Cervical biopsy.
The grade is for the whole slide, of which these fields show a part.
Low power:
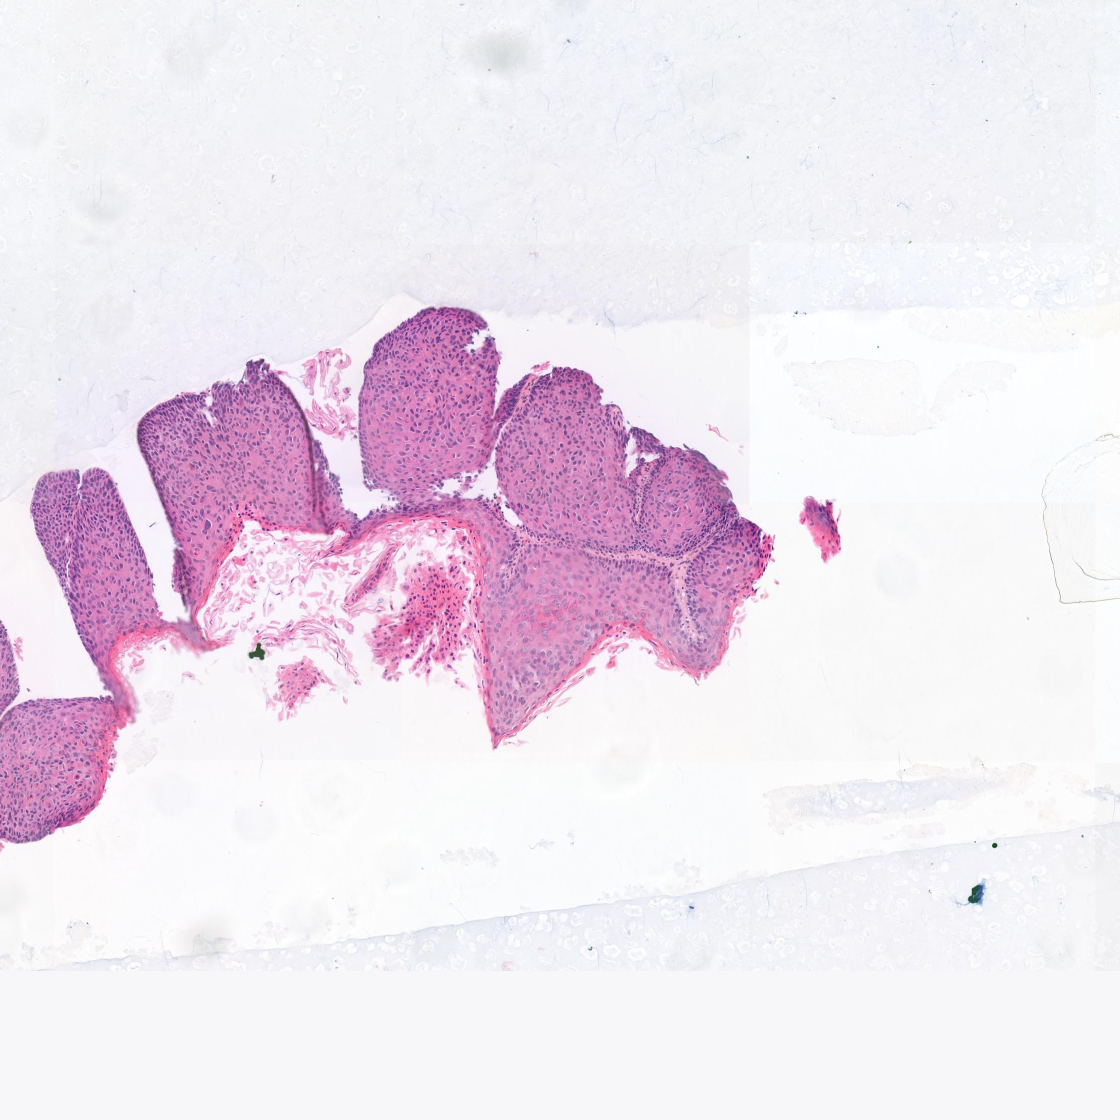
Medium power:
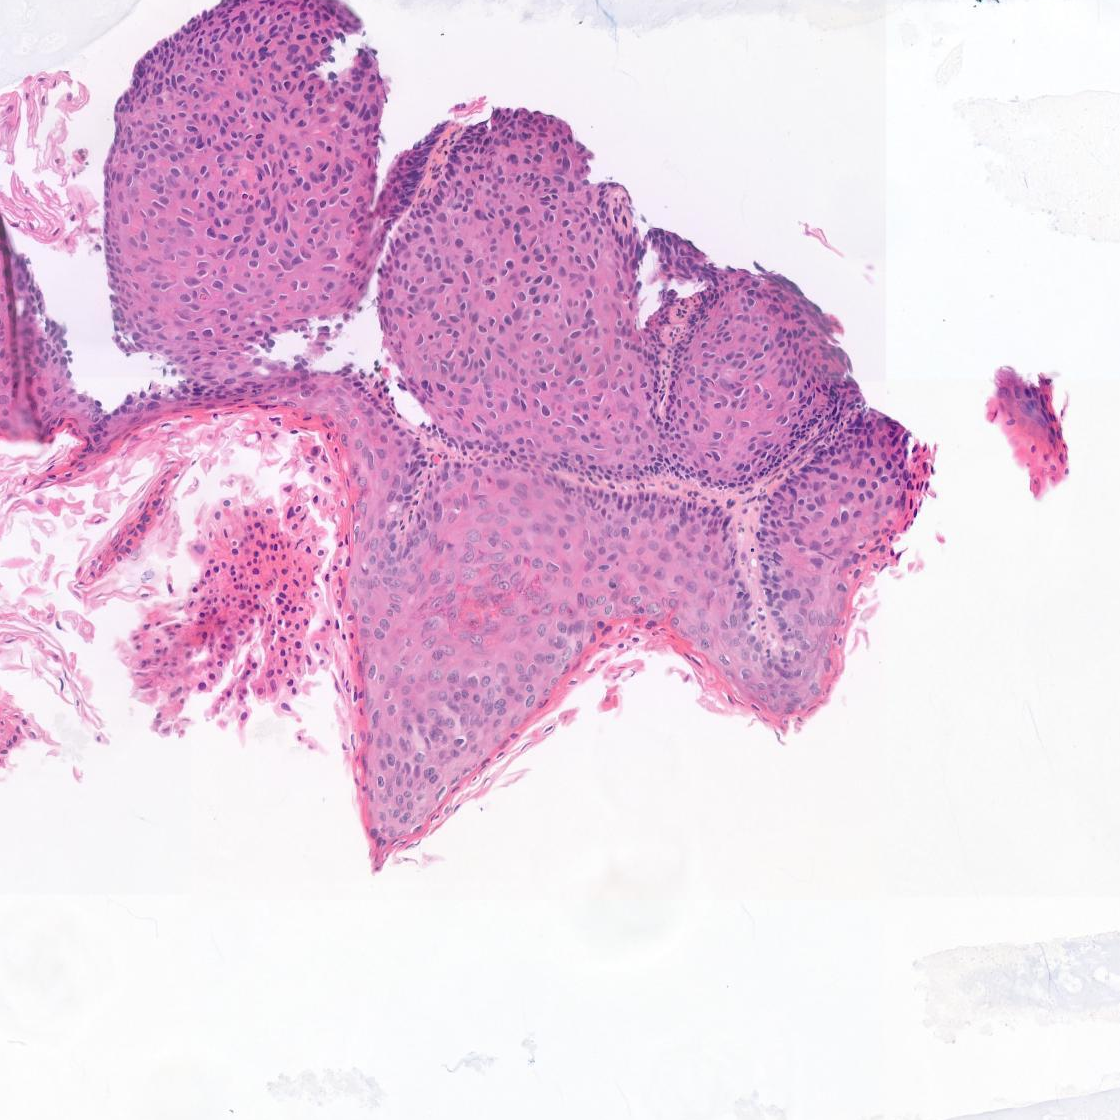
Slide grade: LSIL (low-grade squamous intraepithelial lesion).